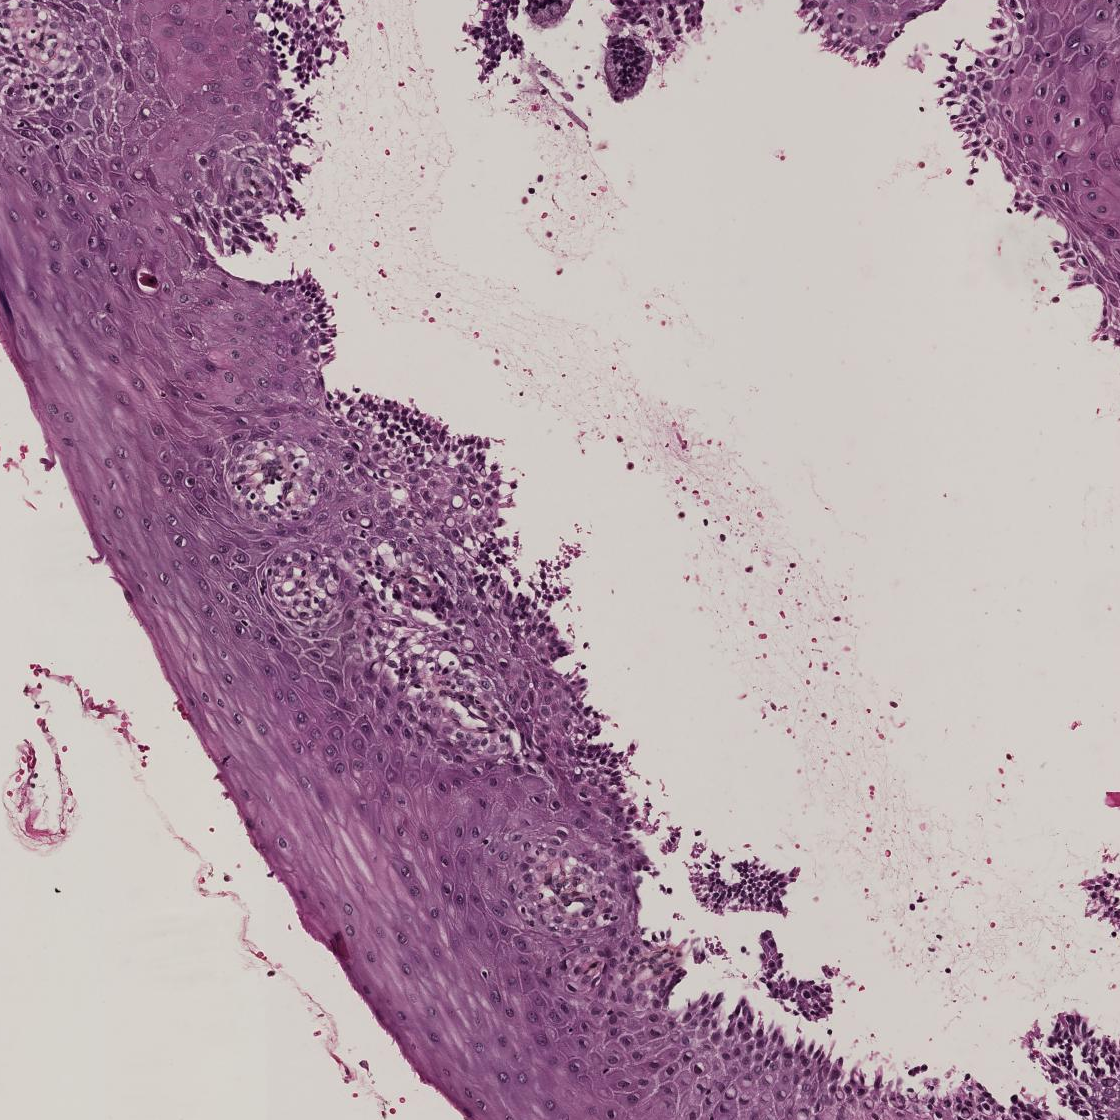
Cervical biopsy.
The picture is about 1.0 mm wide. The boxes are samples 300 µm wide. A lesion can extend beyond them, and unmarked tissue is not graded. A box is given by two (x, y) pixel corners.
Benign: (11, 88)-(343, 420); (303, 628)-(635, 960)